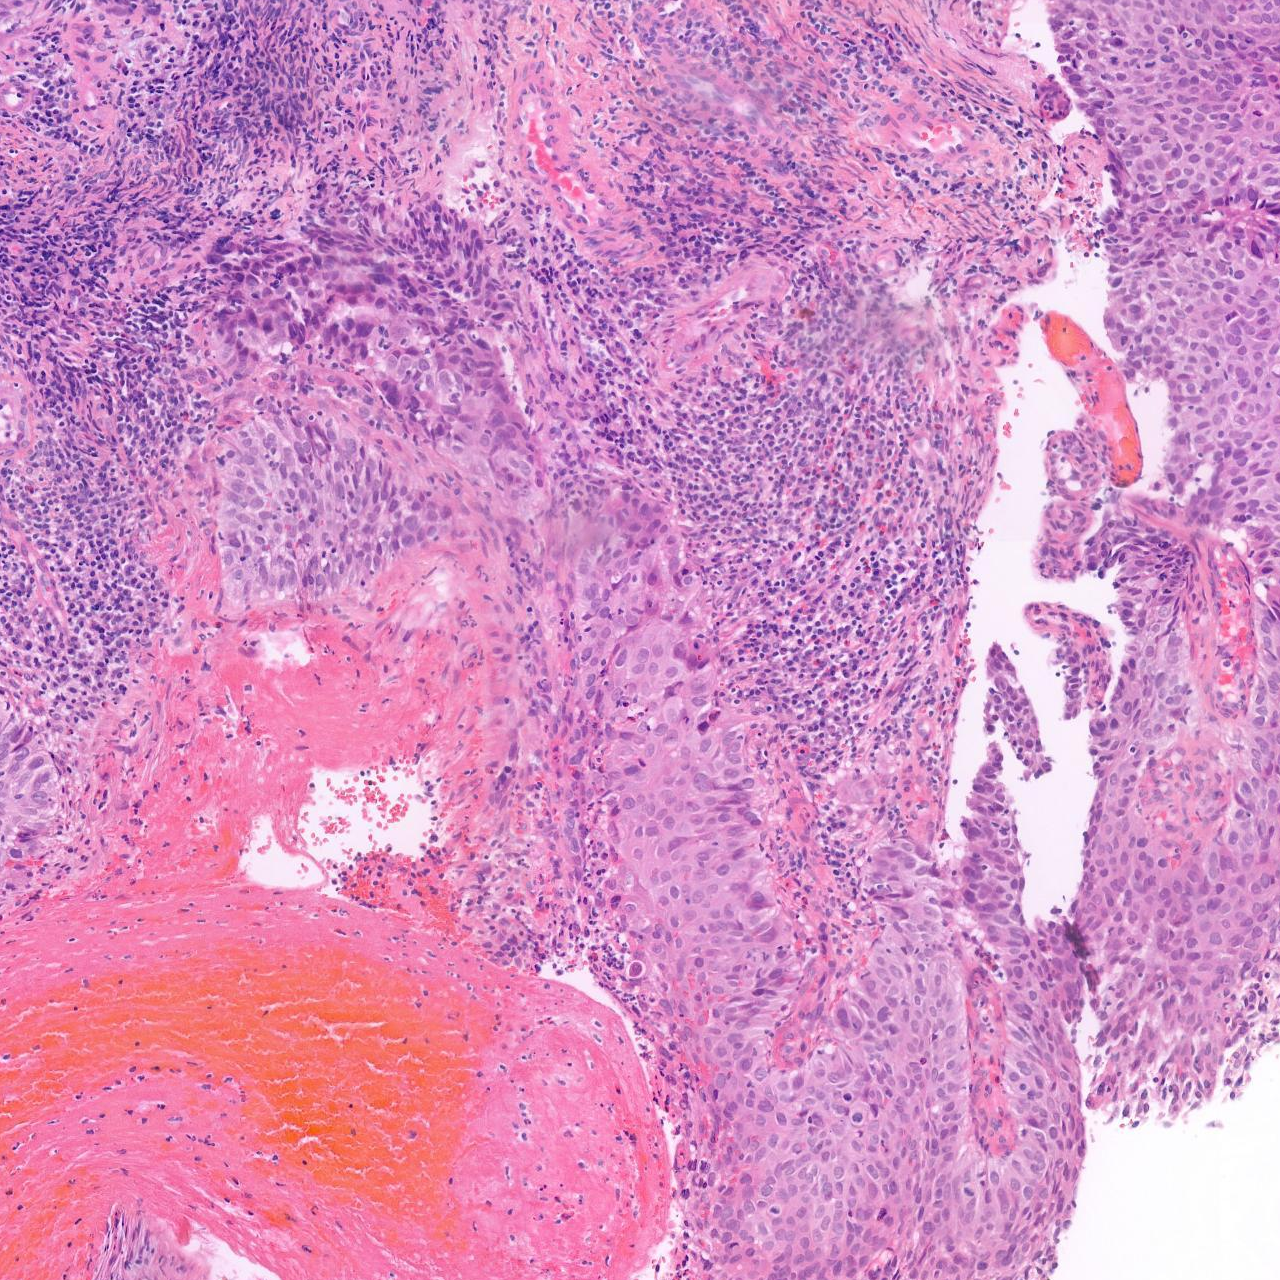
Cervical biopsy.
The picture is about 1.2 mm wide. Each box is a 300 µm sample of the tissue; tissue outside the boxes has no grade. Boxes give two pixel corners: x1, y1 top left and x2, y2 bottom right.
Invasive cancer (squamous carcinoma): x1=709 y1=719 x2=1018 y2=1029